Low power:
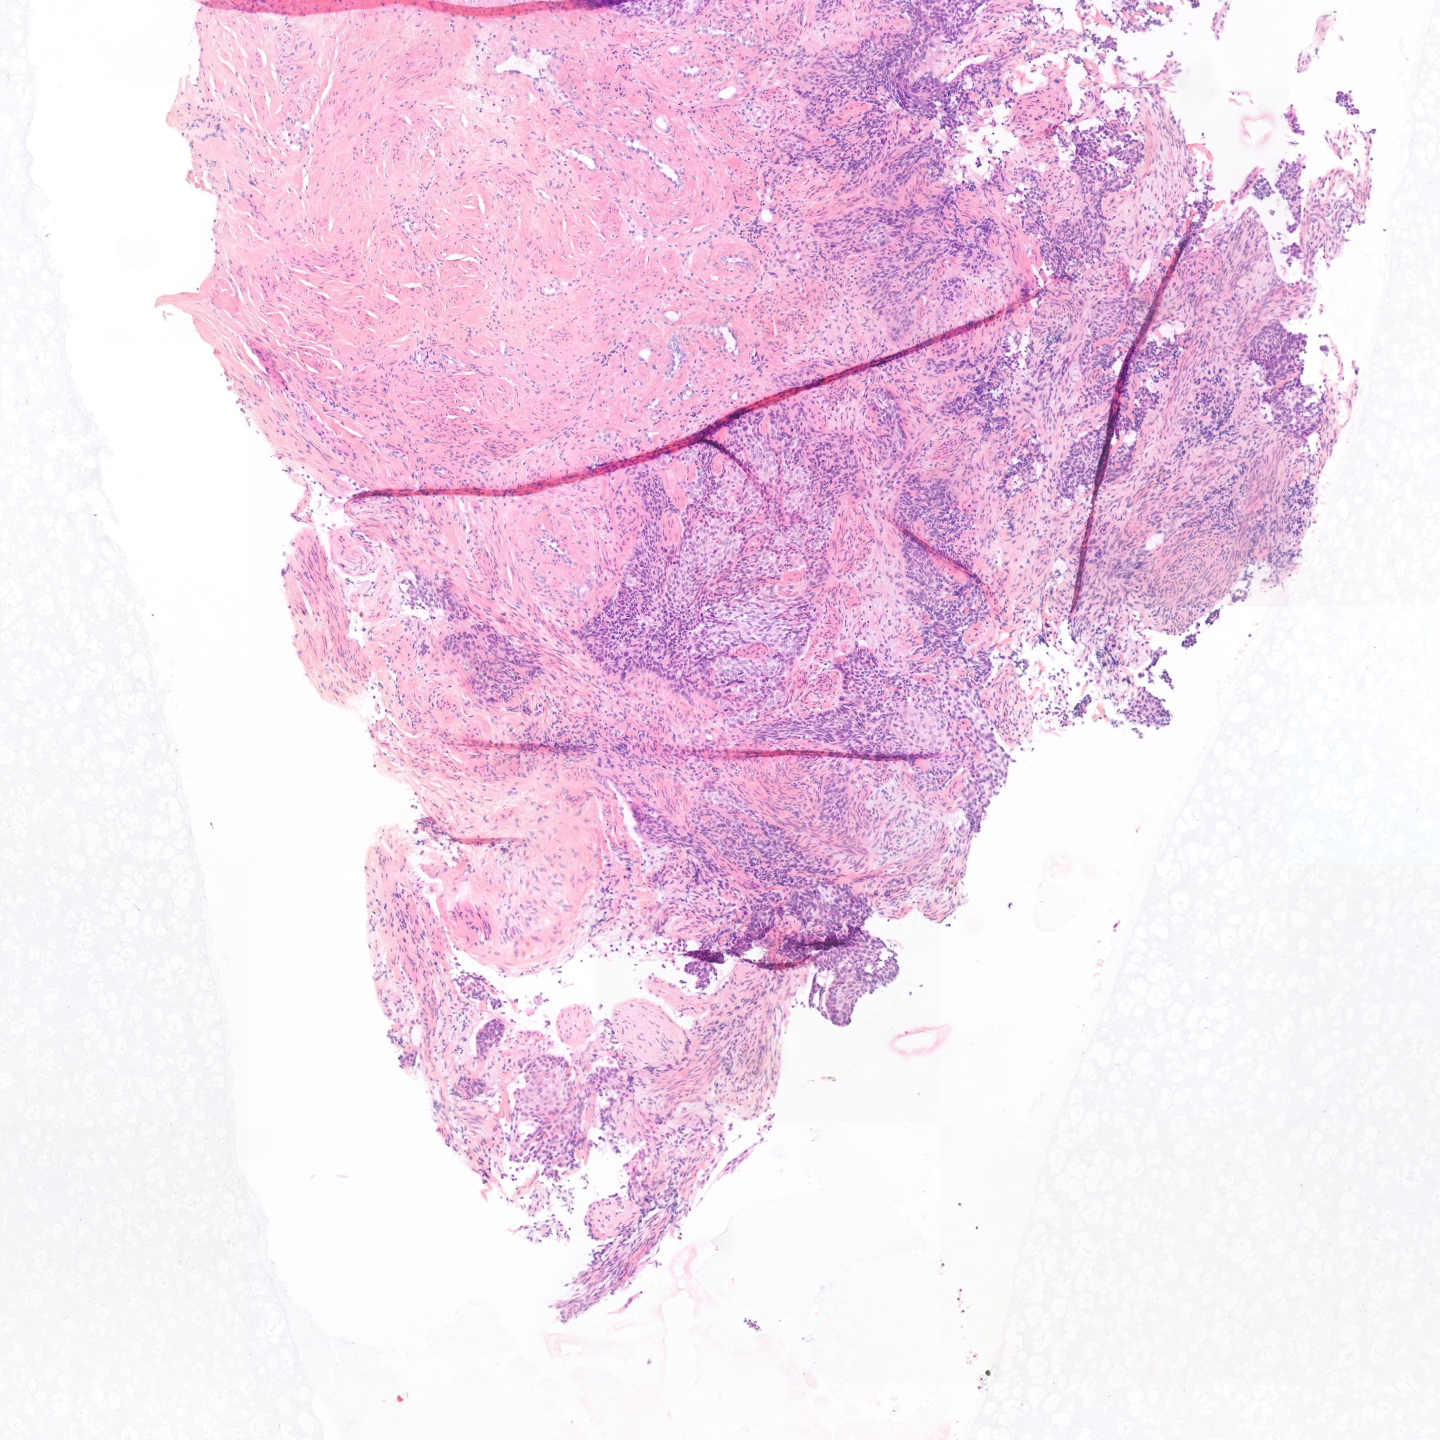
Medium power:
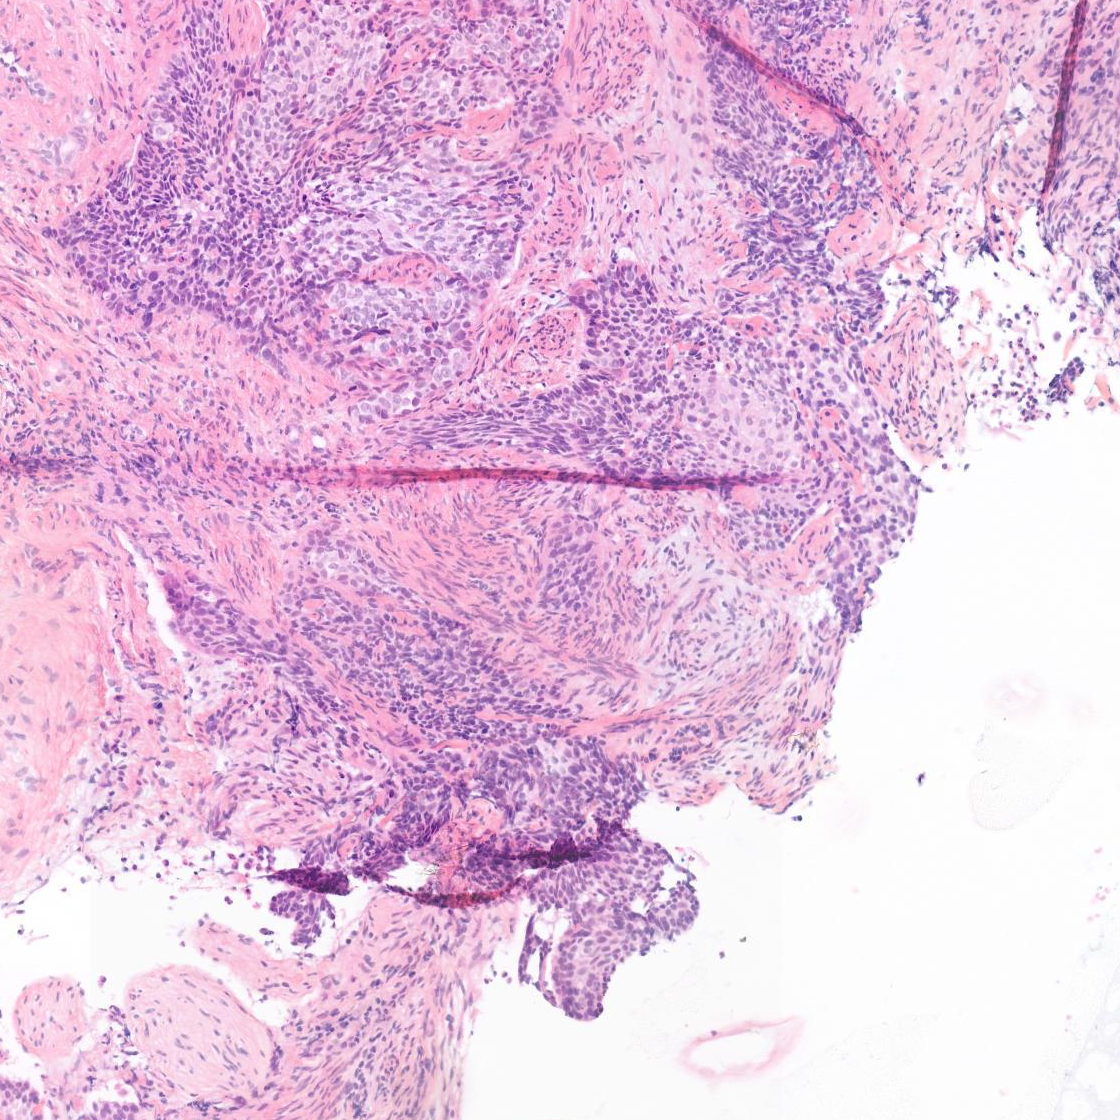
Biopsy of the uterine cervix.
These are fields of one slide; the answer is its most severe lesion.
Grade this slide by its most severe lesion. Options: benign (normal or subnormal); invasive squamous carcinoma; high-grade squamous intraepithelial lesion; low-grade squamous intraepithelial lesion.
Invasive squamous carcinoma.